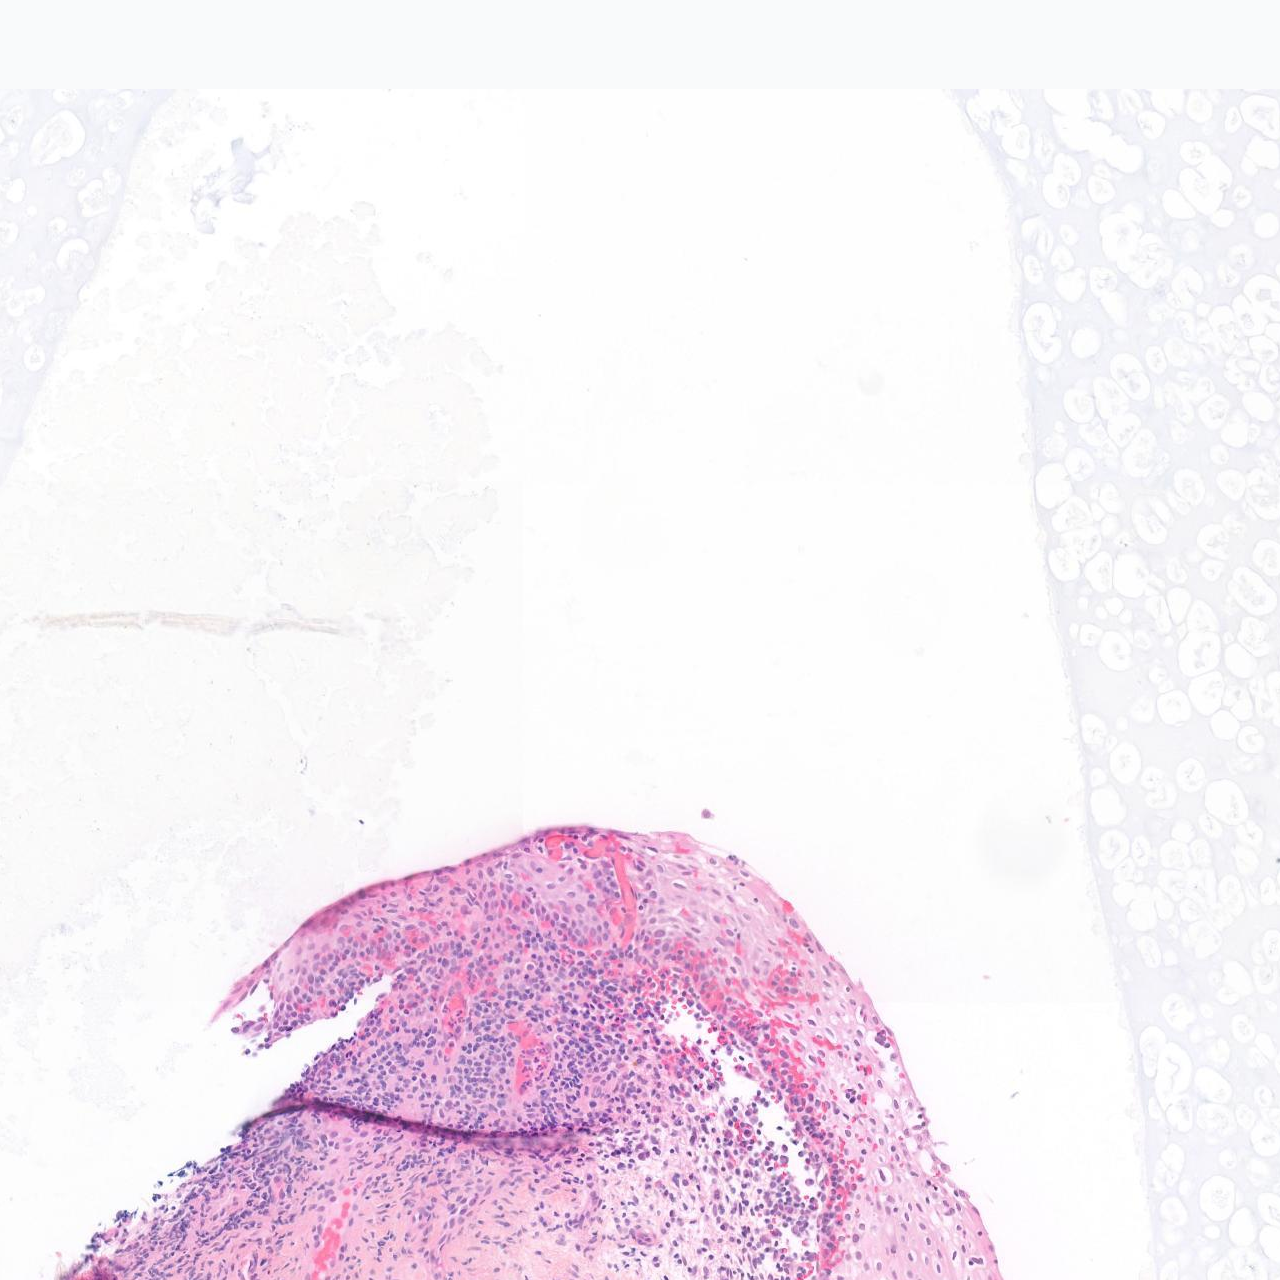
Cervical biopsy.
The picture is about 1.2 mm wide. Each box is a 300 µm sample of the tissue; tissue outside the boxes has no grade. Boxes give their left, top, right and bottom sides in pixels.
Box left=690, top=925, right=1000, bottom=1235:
Low-grade squamous intraepithelial lesion.
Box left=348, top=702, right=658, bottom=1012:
Low-grade squamous intraepithelial lesion.